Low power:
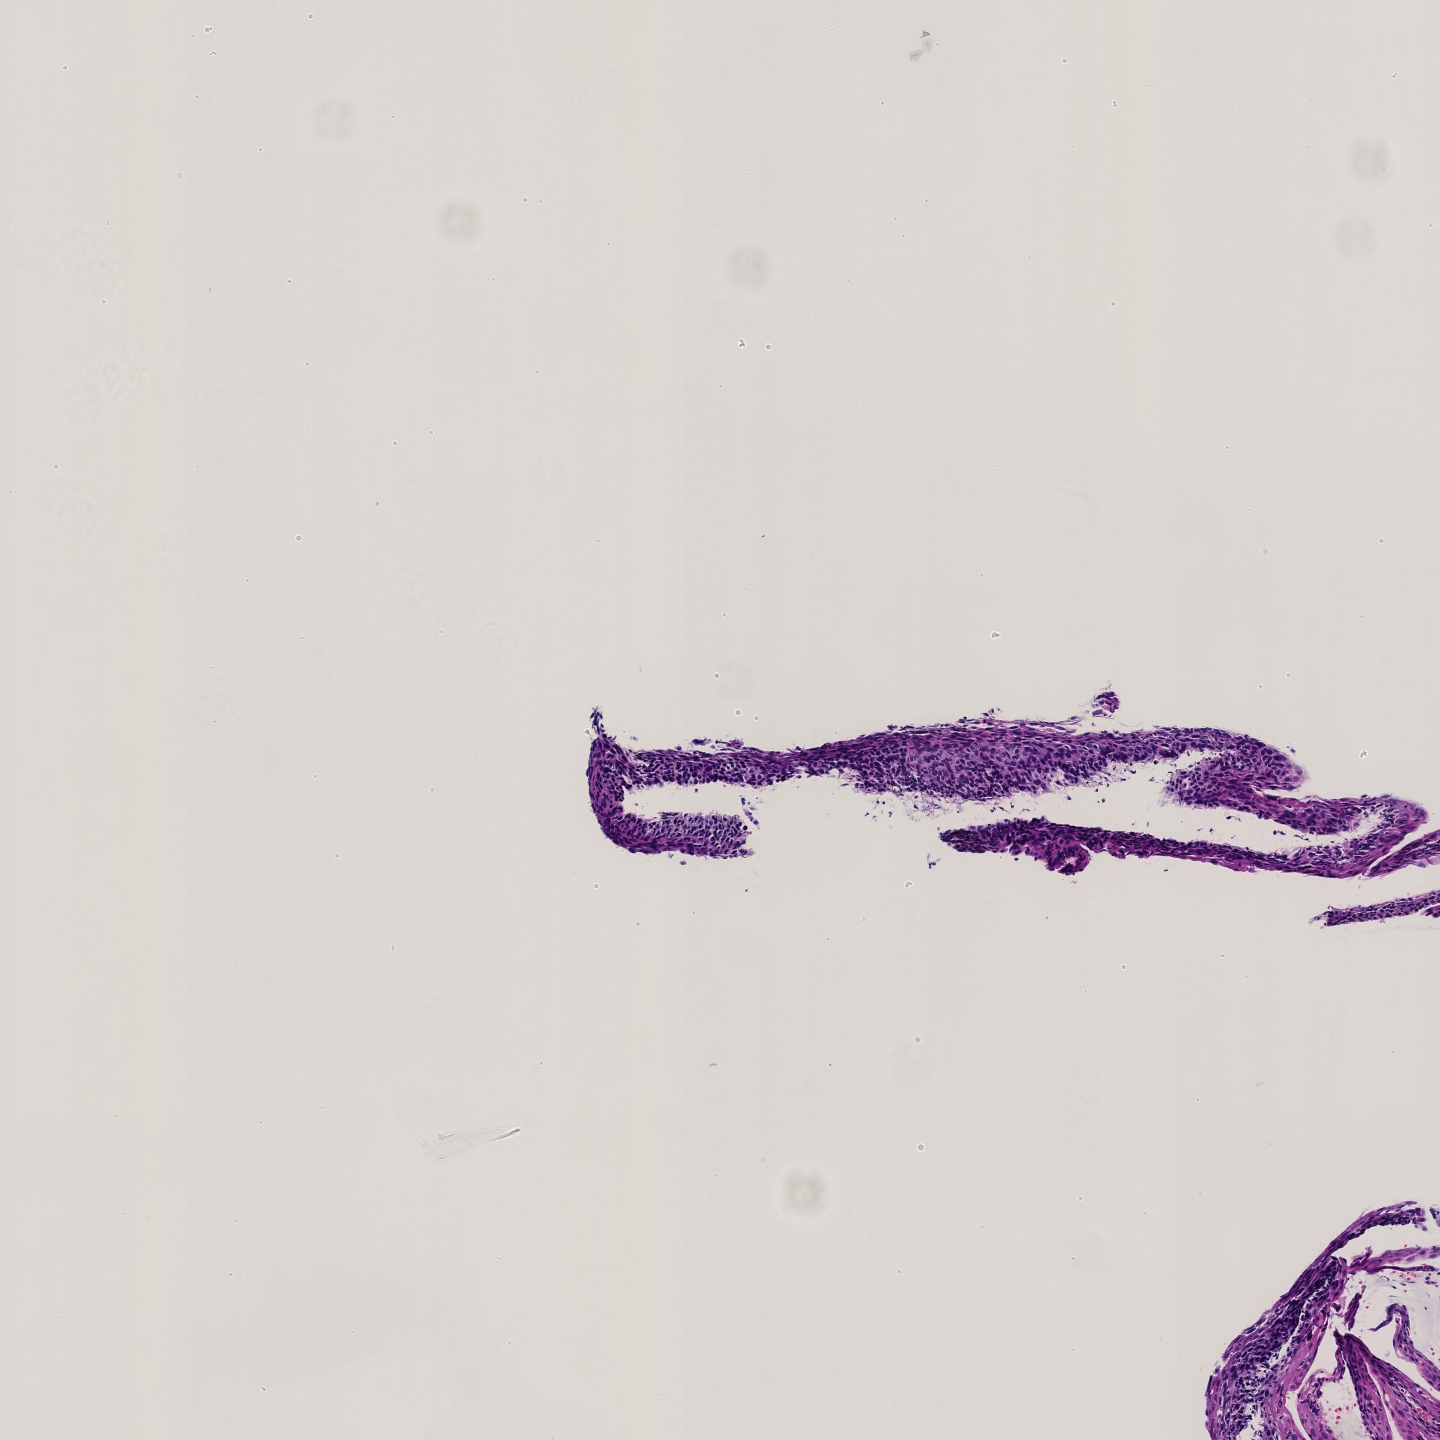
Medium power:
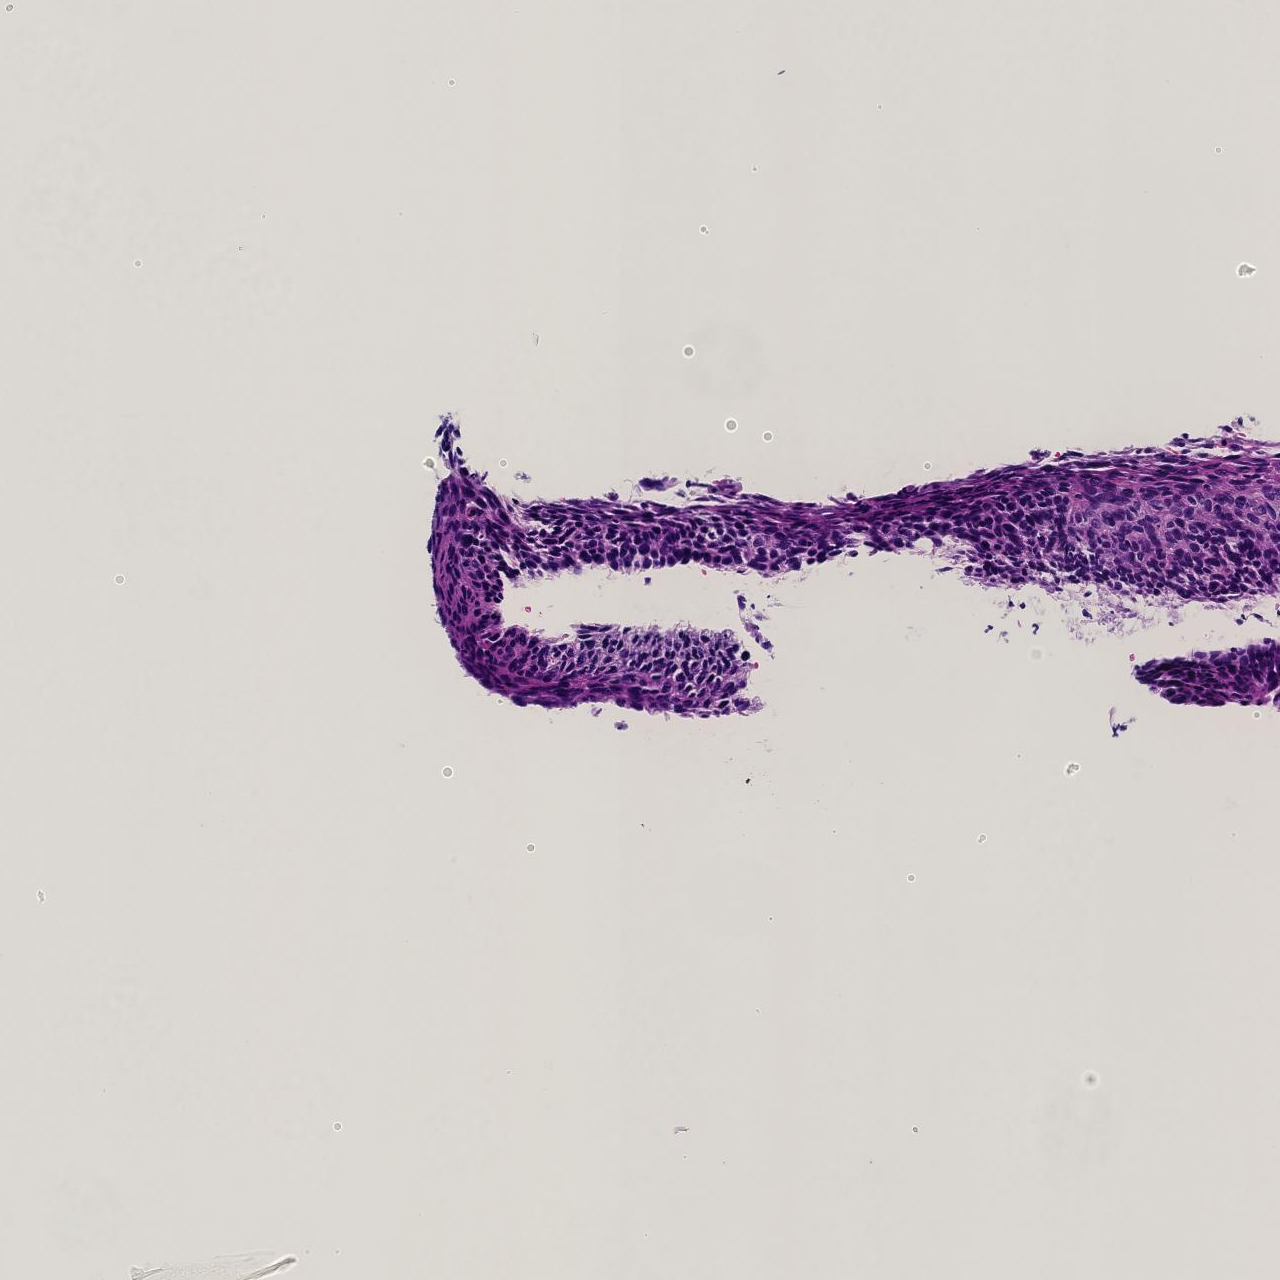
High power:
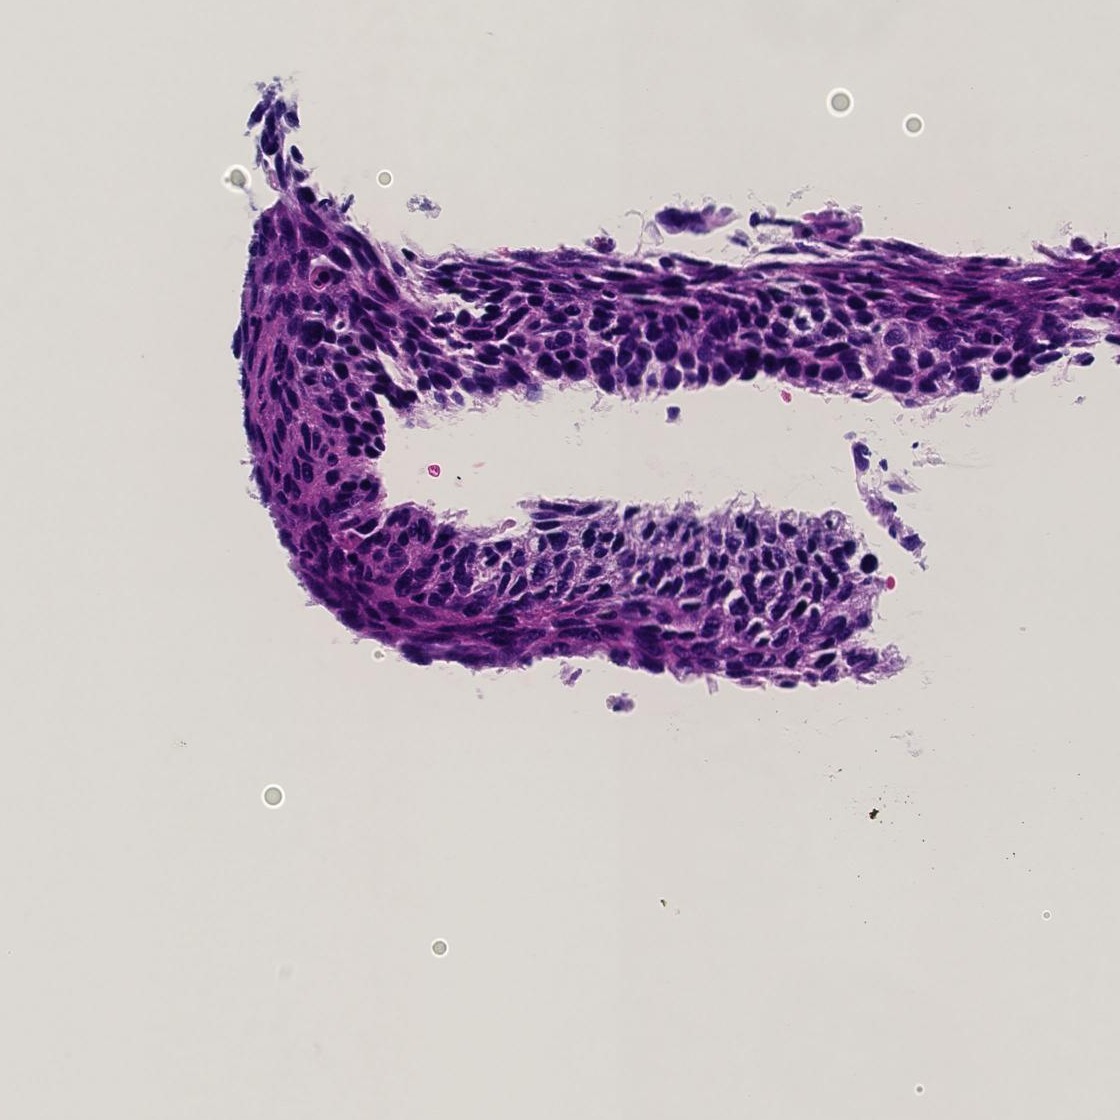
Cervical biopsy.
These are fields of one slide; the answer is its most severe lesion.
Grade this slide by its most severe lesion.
Slide grade: high-grade squamous intraepithelial lesion.